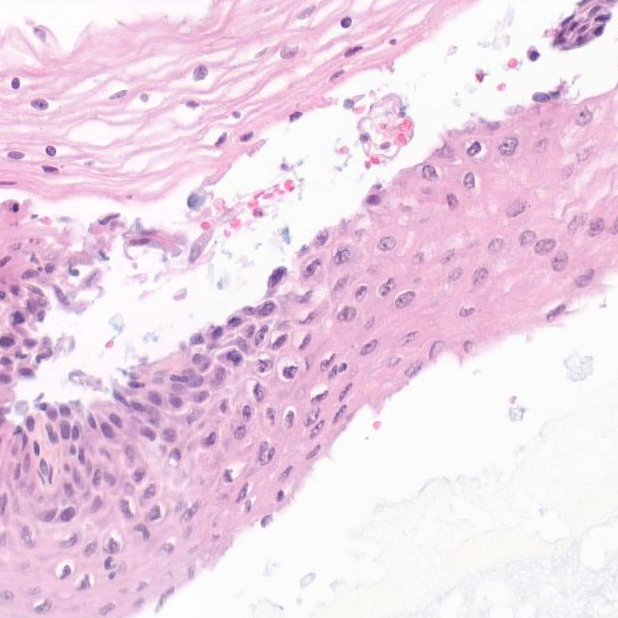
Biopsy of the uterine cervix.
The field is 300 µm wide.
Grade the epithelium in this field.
Benign.